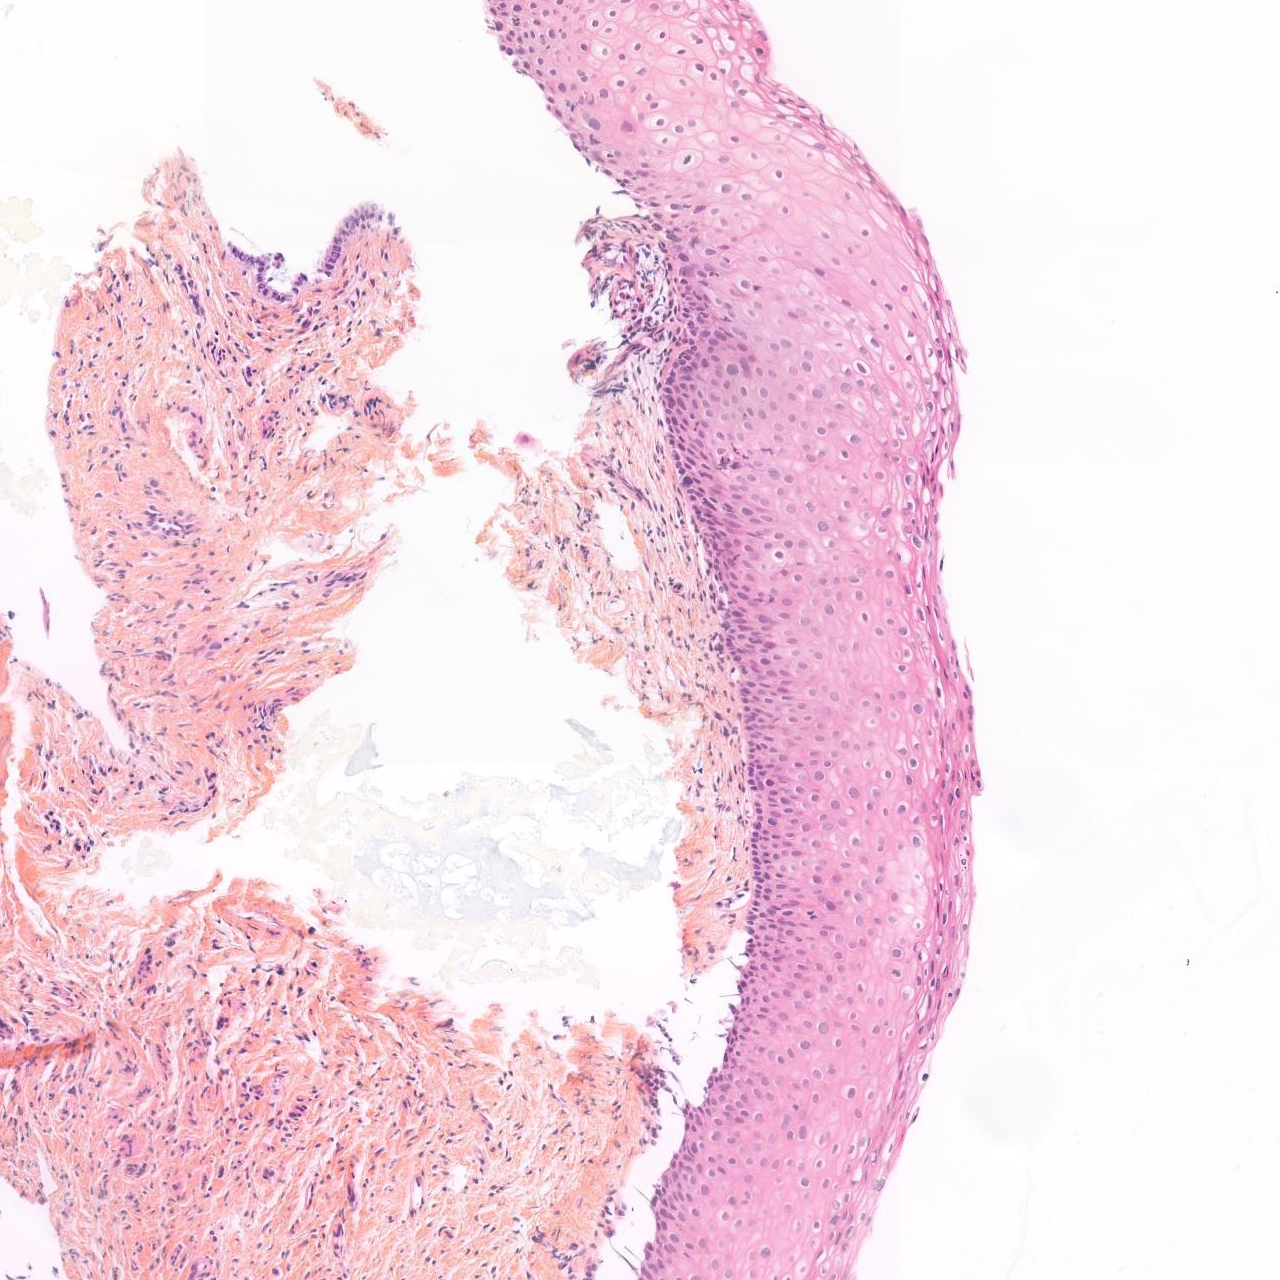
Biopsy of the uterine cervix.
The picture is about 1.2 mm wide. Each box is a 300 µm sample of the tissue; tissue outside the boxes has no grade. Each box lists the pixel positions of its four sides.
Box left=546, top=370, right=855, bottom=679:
Benign (normal or subnormal).